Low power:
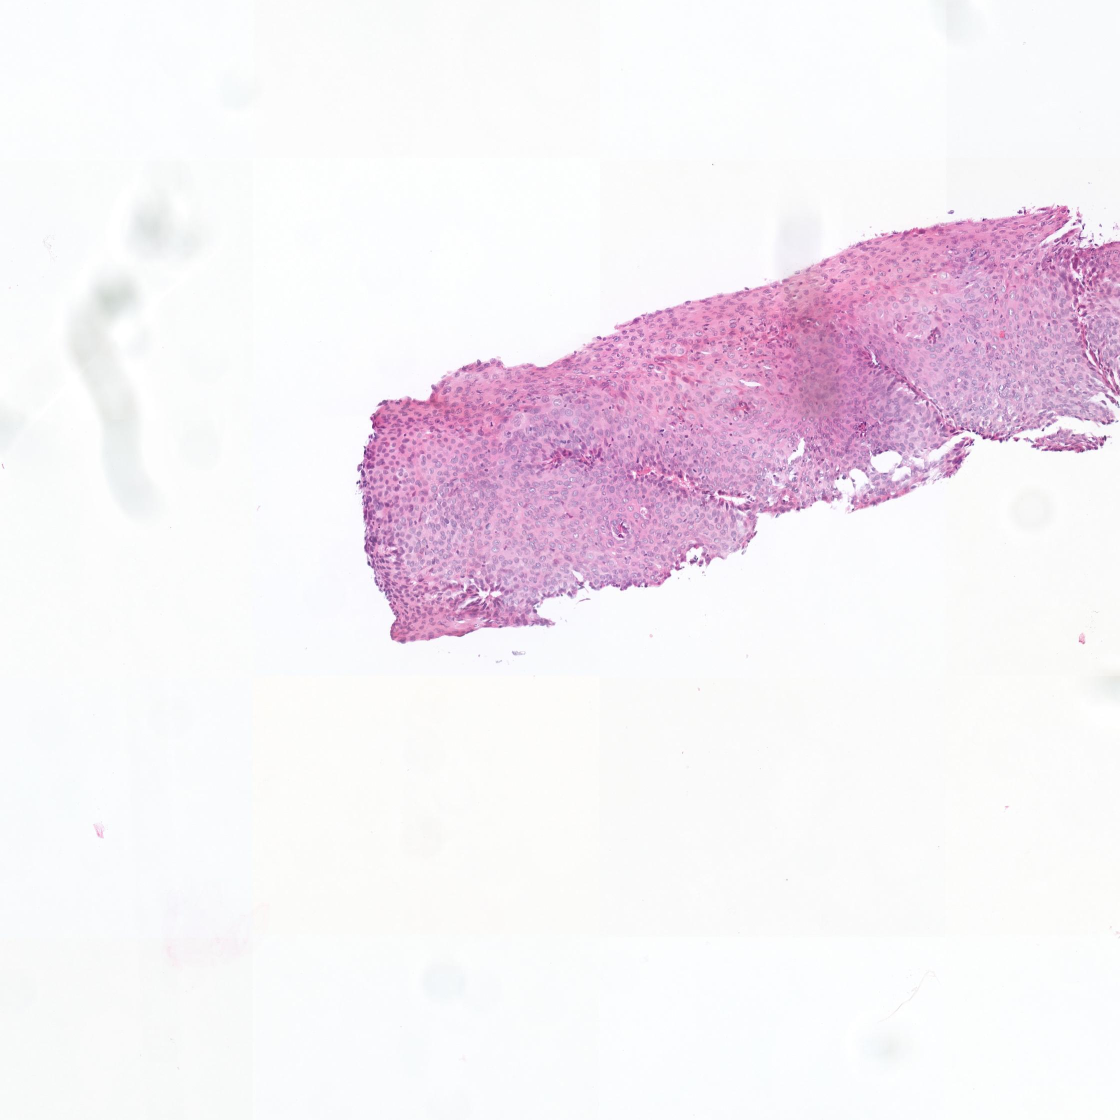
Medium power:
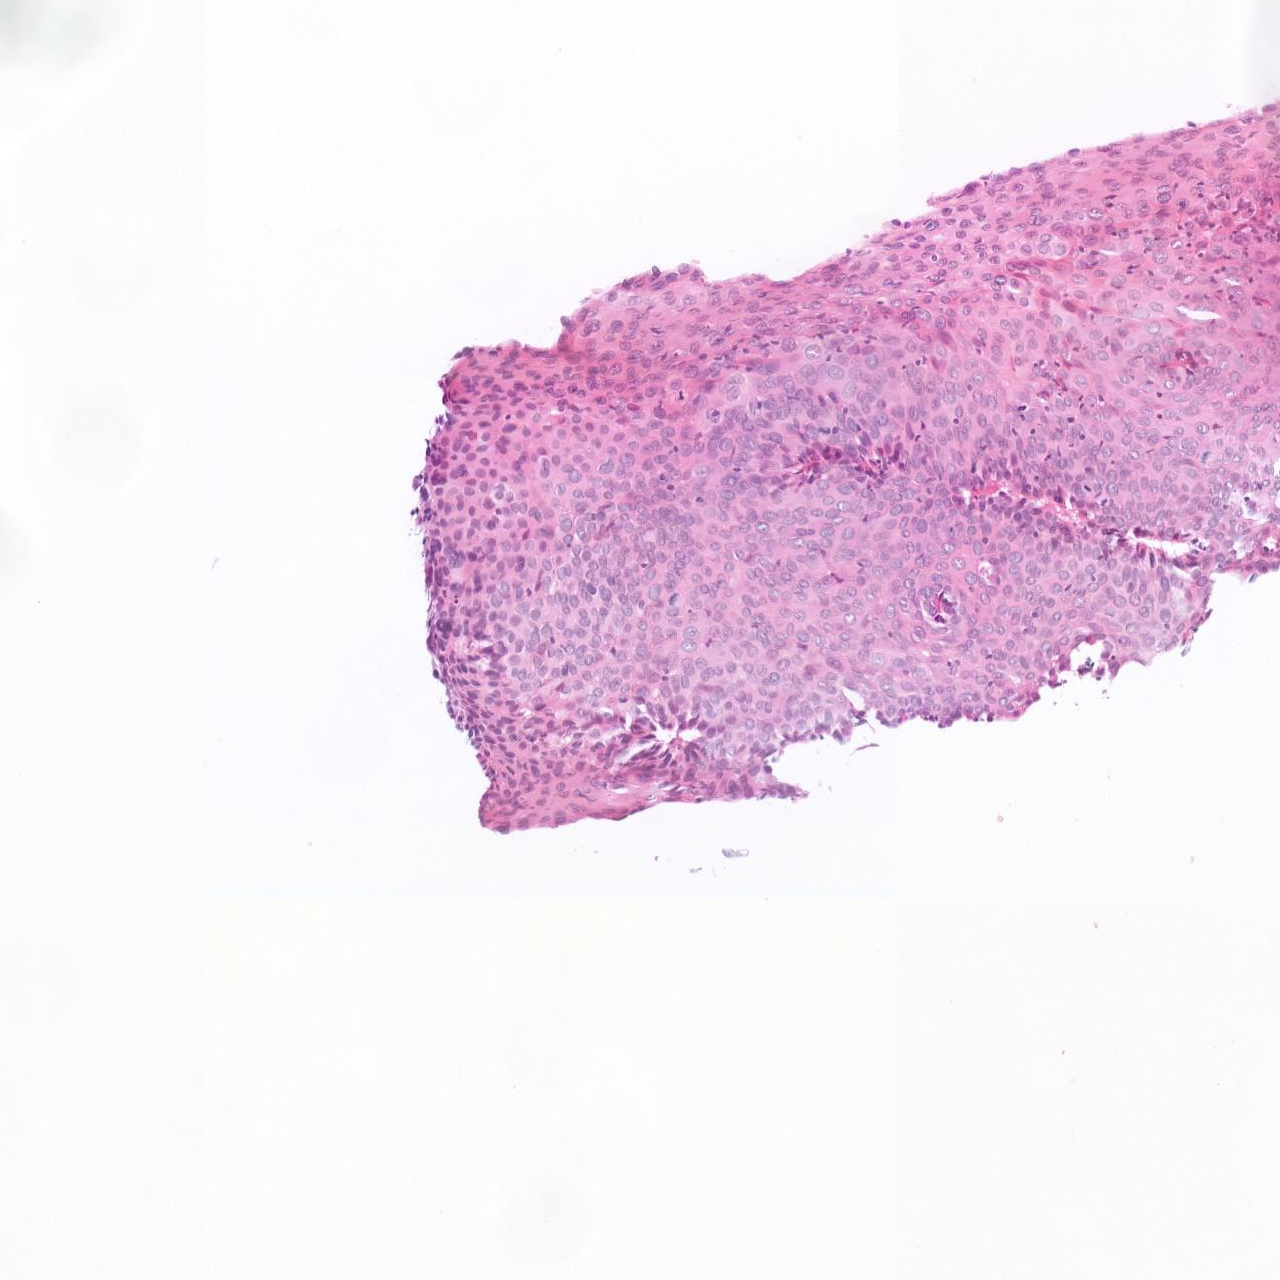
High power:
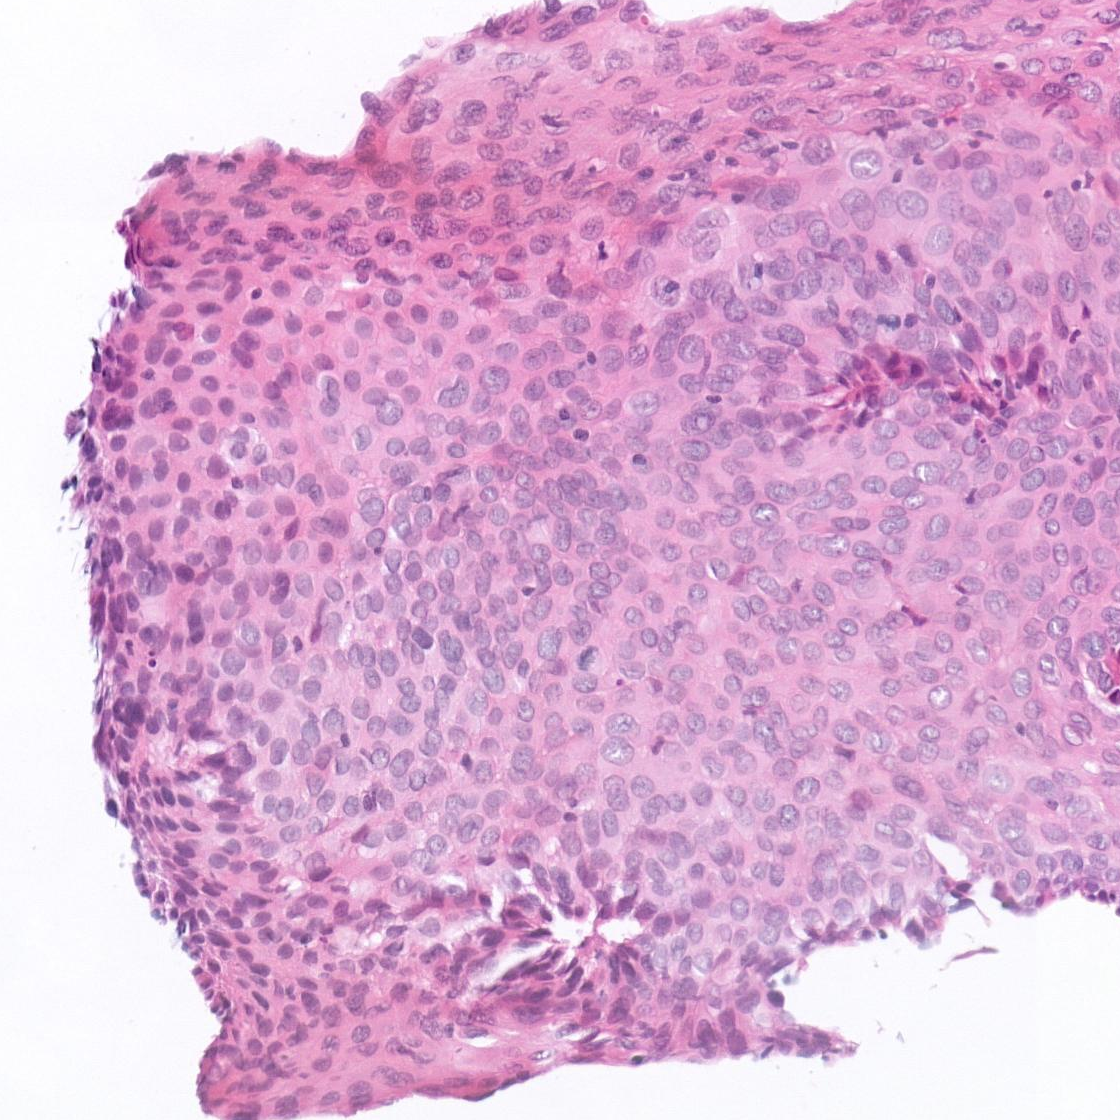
Cervical biopsy.
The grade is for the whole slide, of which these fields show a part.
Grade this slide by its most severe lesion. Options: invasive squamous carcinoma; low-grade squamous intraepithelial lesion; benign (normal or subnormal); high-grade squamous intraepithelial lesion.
High-grade squamous intraepithelial lesion.